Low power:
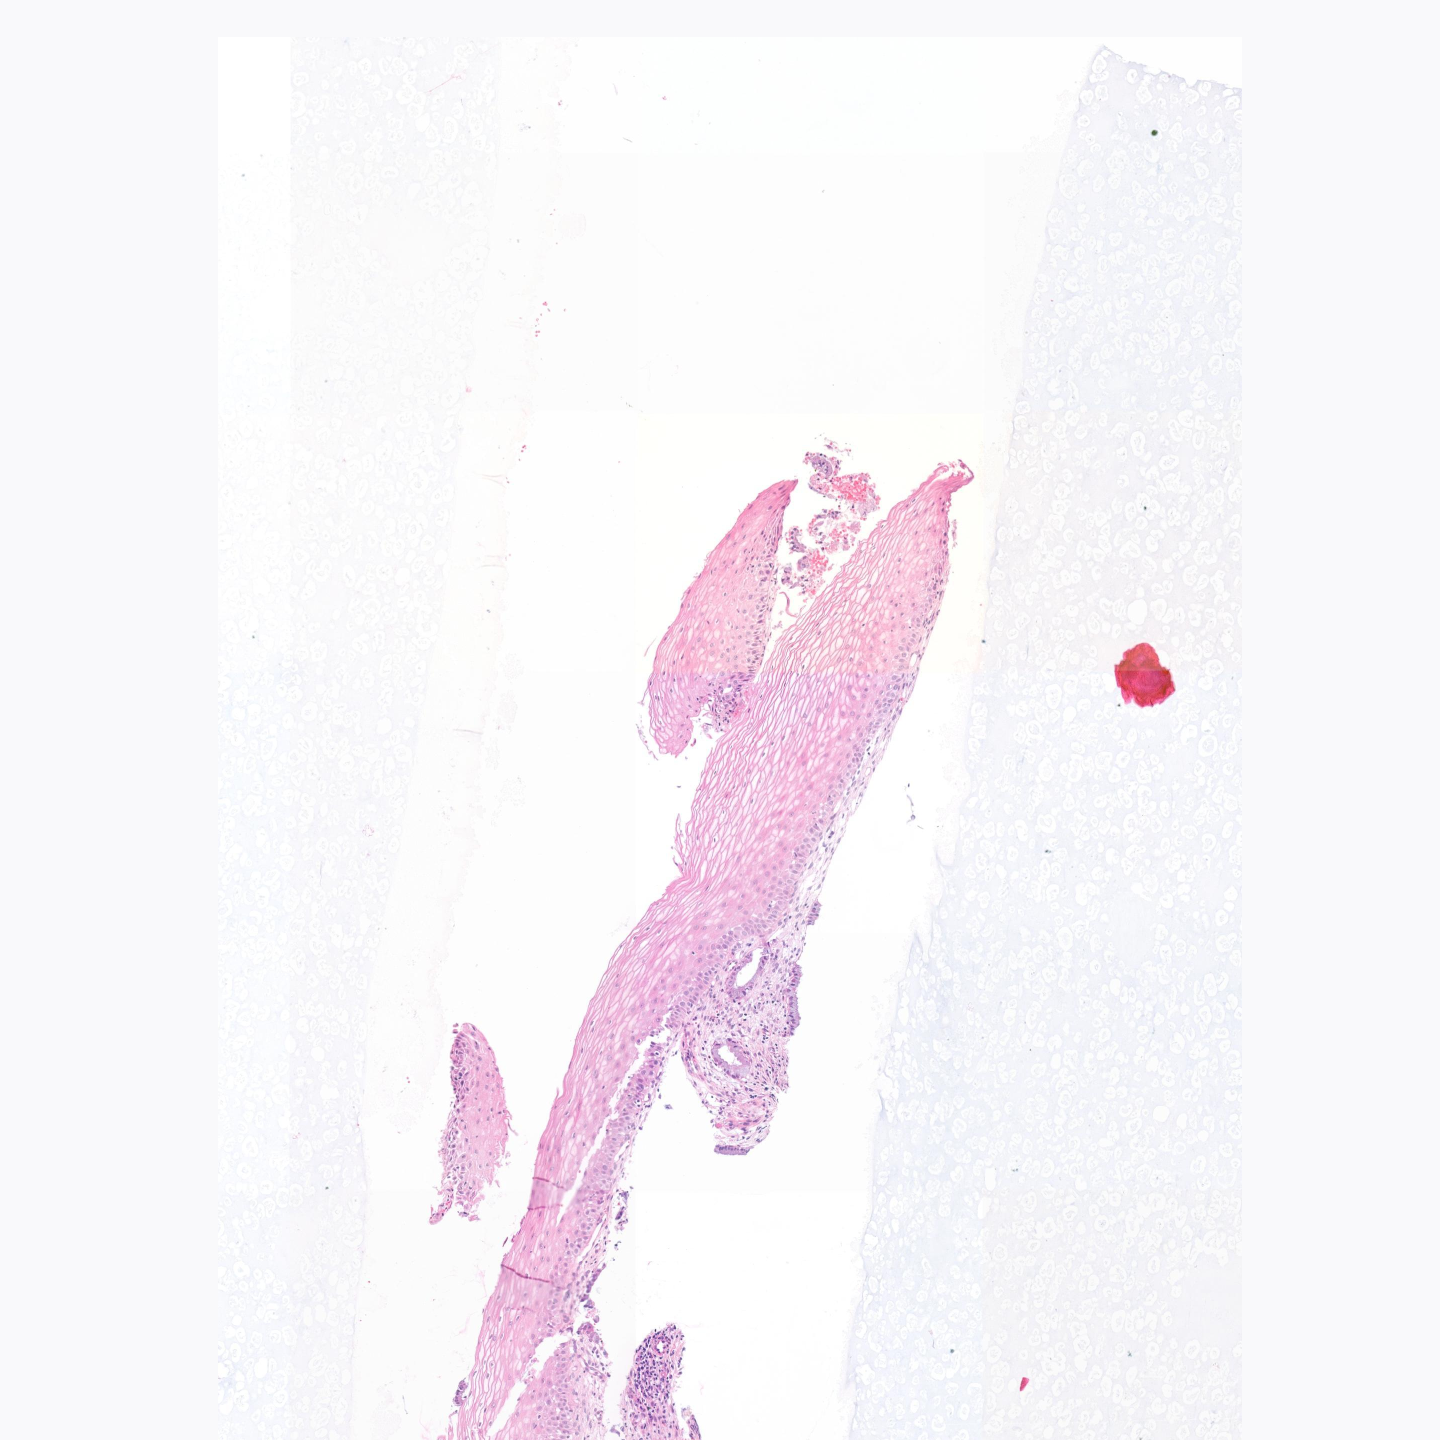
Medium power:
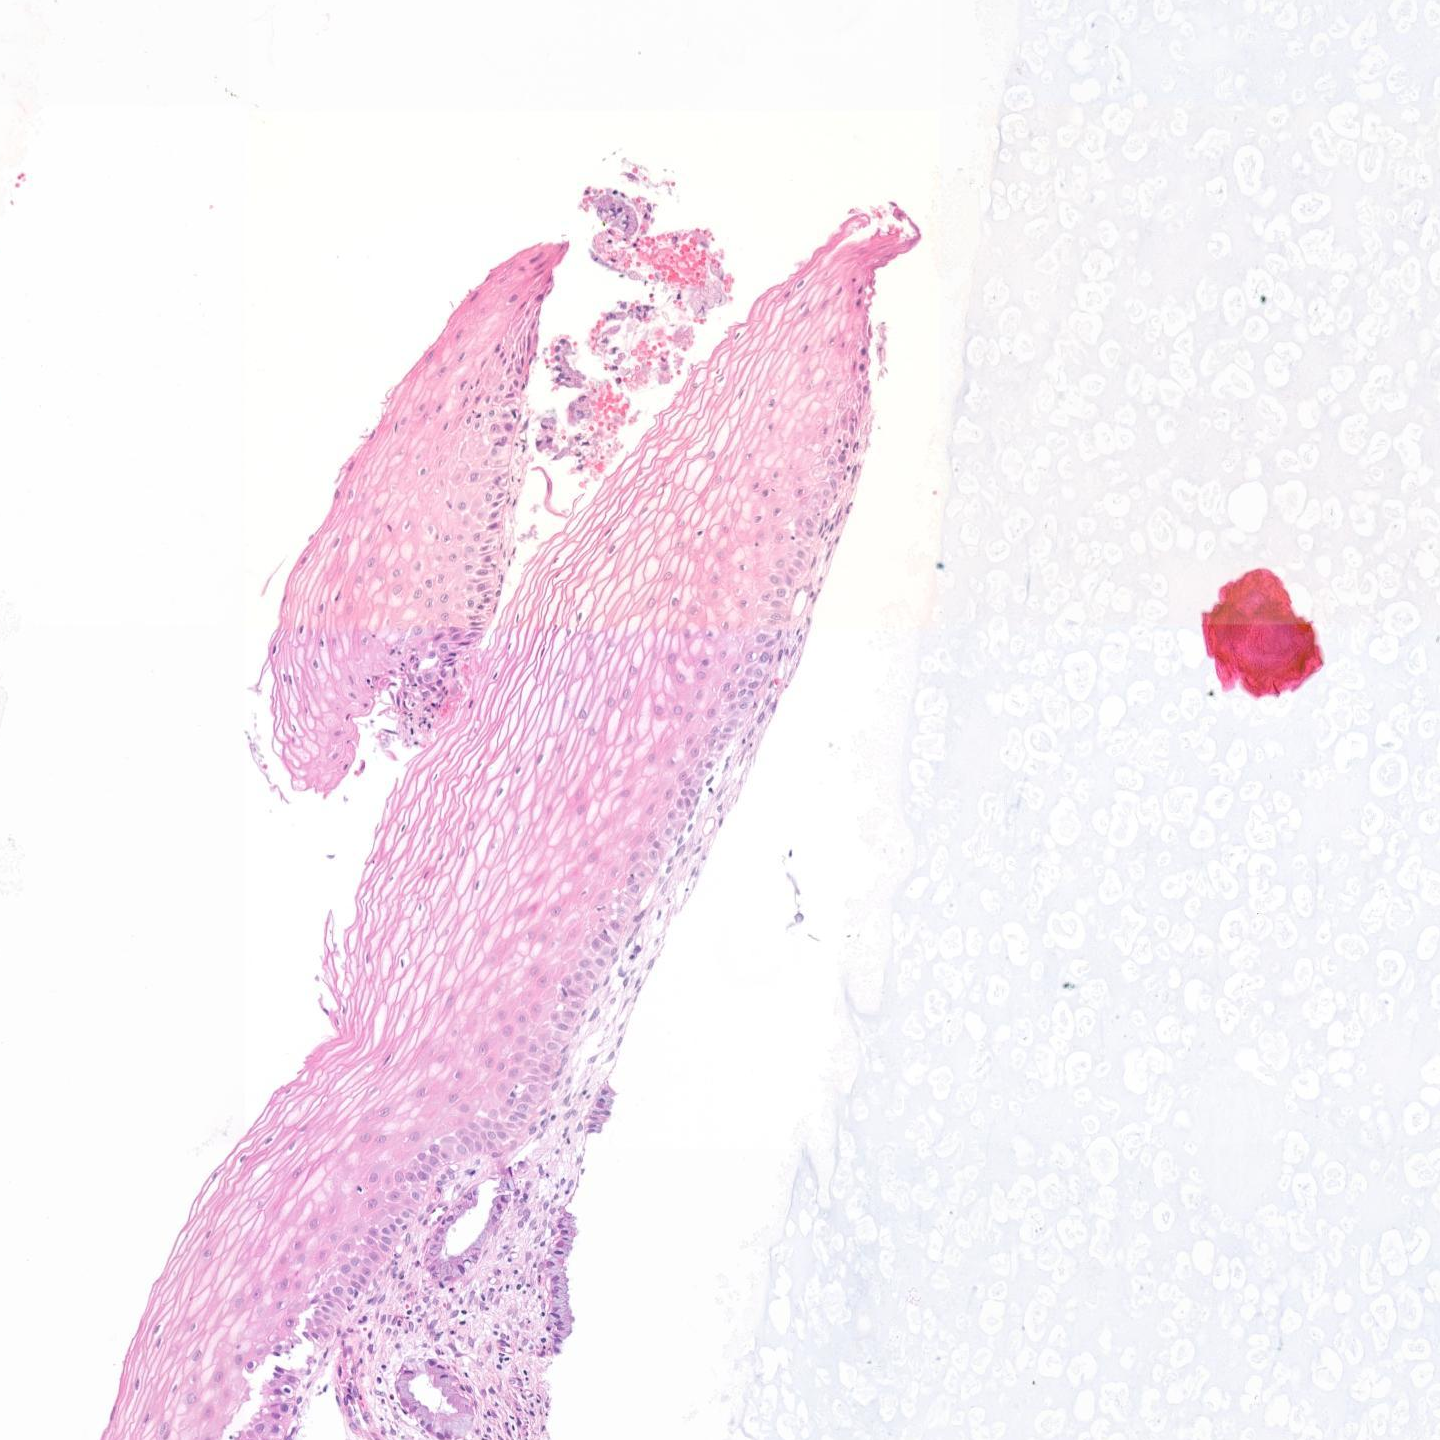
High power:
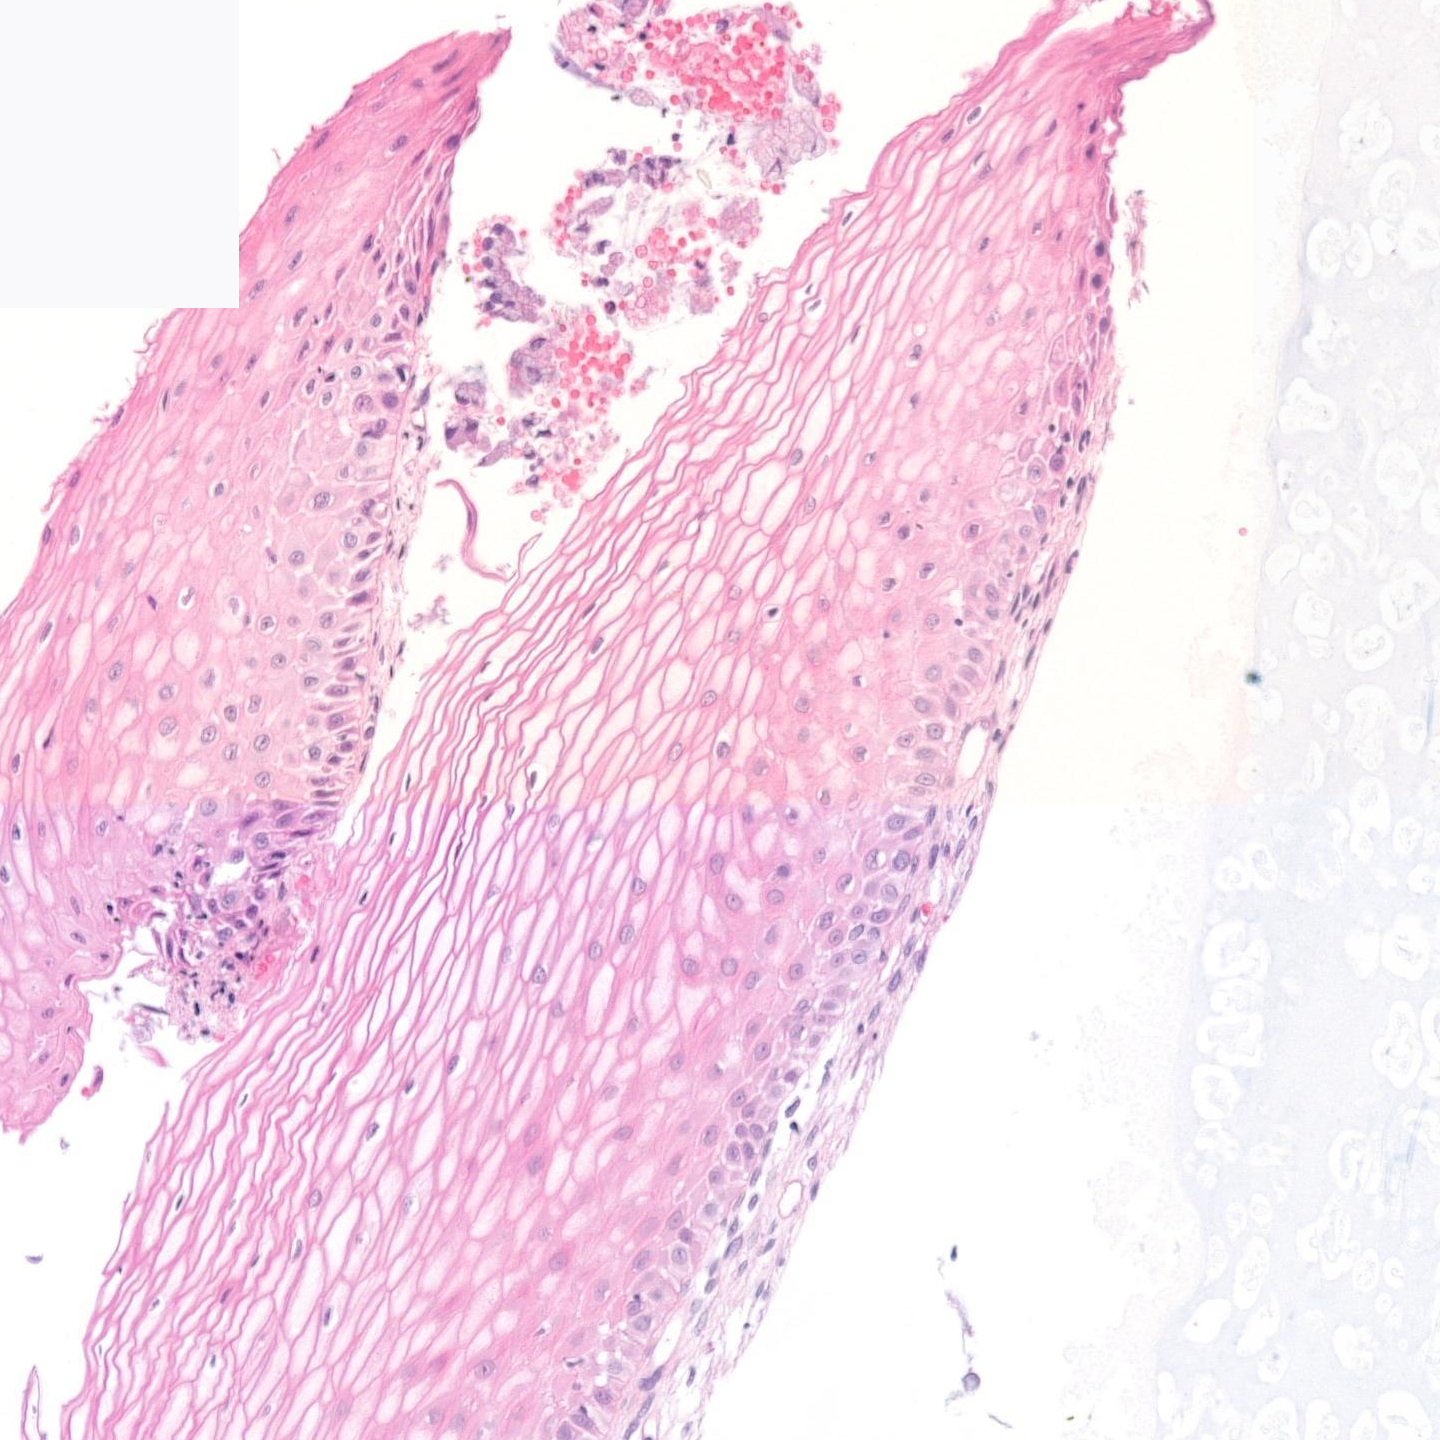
Cervical biopsy.
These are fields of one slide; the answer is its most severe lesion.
LSIL (low-grade squamous intraepithelial lesion).